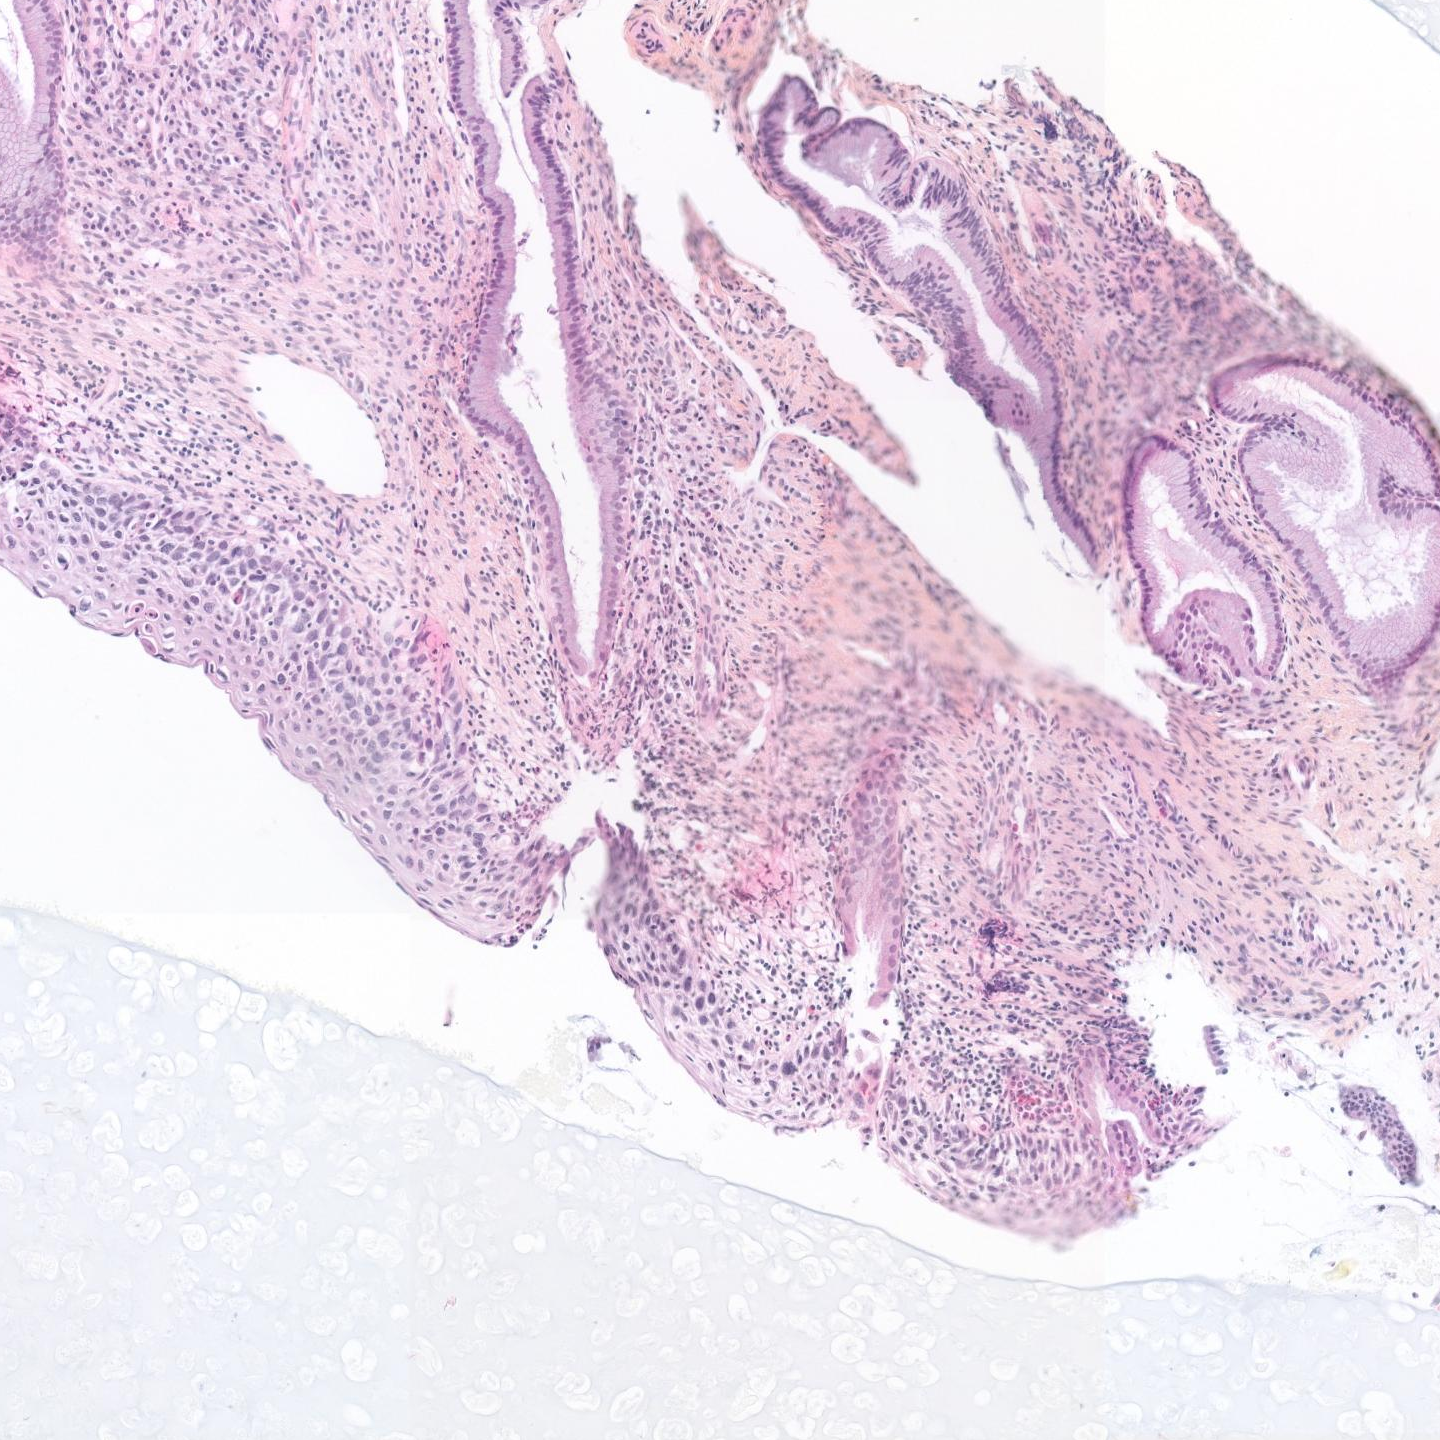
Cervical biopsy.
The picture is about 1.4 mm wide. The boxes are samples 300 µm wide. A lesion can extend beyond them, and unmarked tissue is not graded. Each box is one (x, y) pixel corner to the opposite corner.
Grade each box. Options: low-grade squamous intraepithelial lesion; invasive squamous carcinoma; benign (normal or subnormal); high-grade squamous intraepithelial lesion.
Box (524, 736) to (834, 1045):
High-grade squamous intraepithelial lesion.
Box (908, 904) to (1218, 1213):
High-grade squamous intraepithelial lesion.
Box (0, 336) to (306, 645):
High-grade squamous intraepithelial lesion.